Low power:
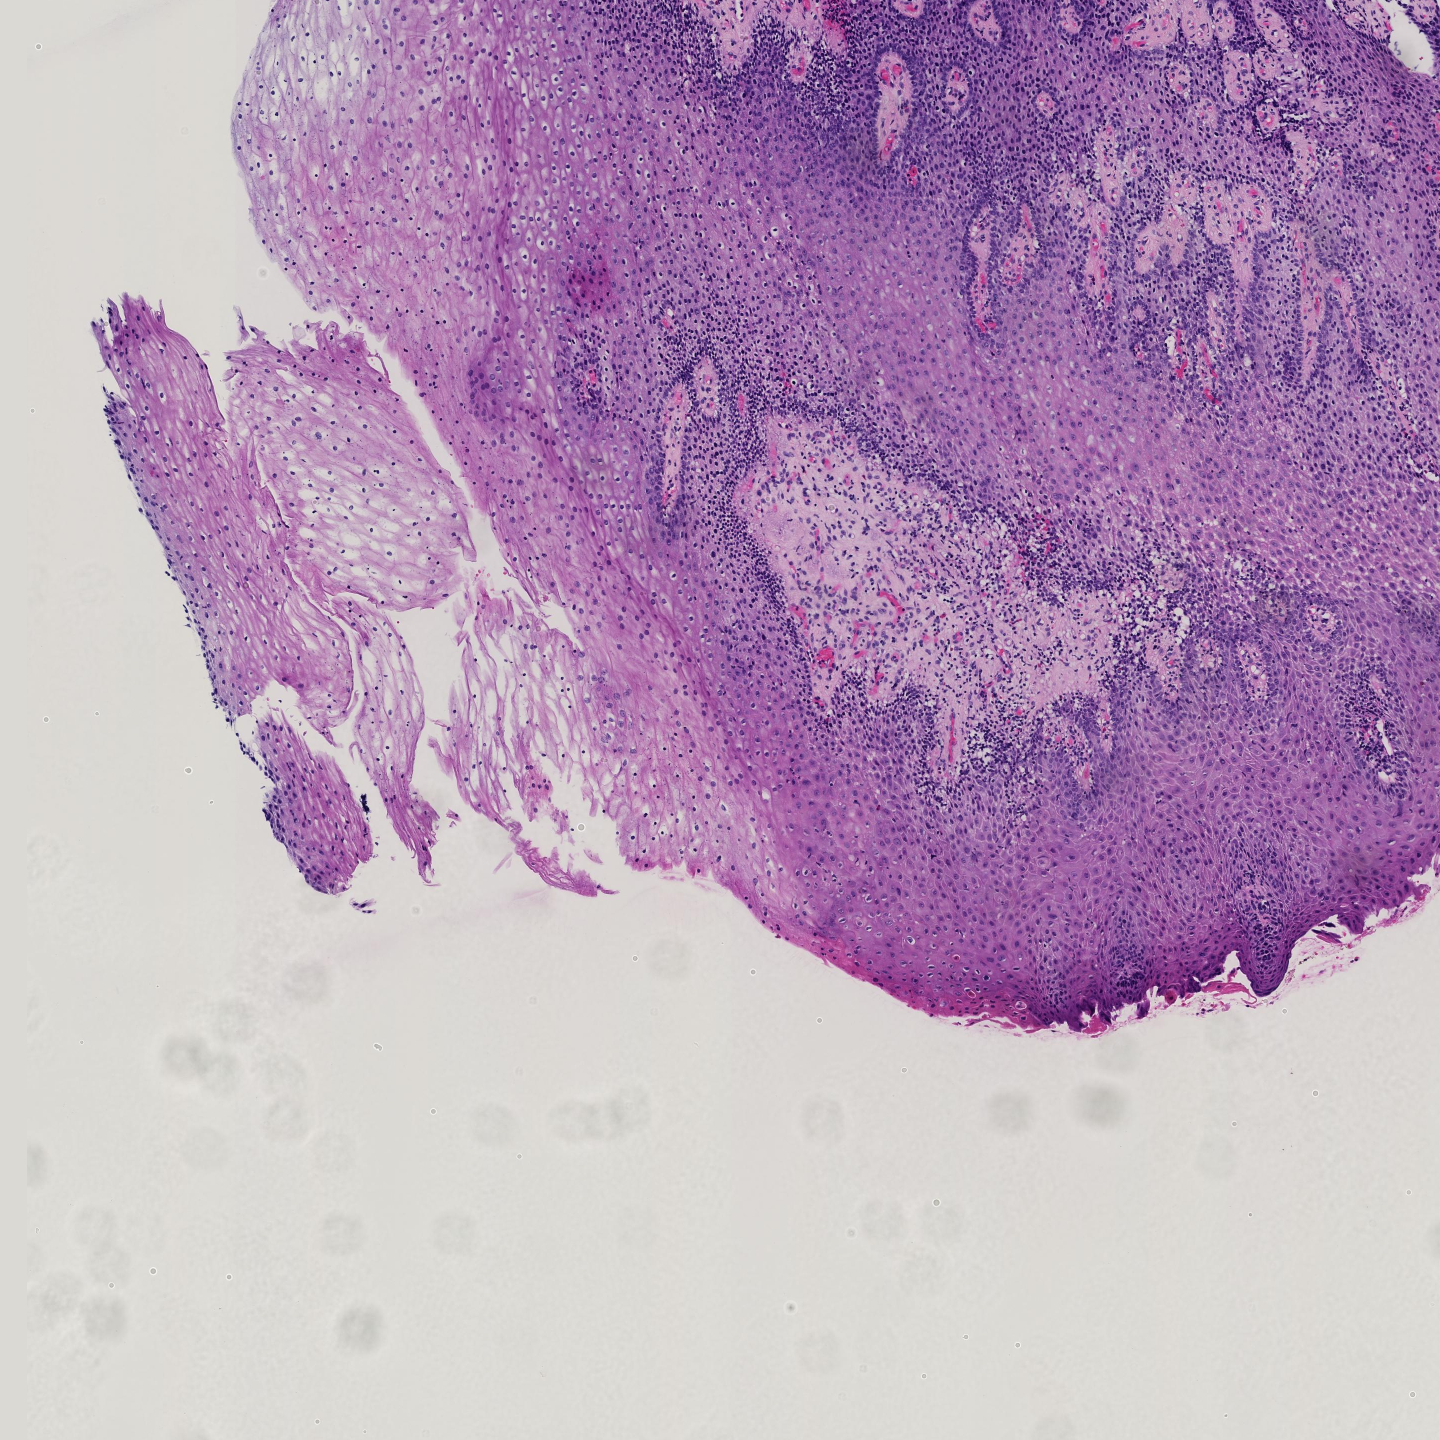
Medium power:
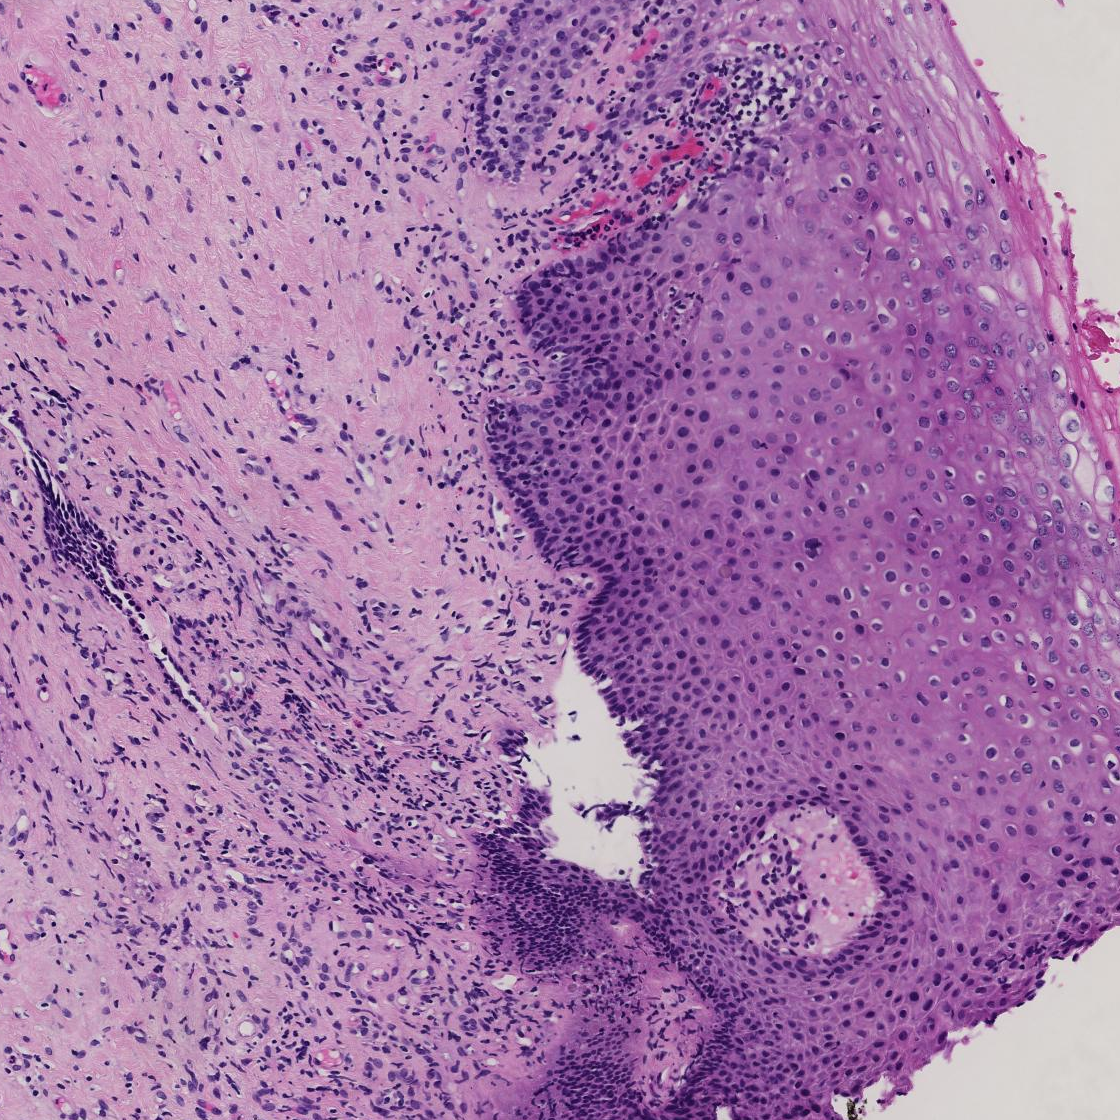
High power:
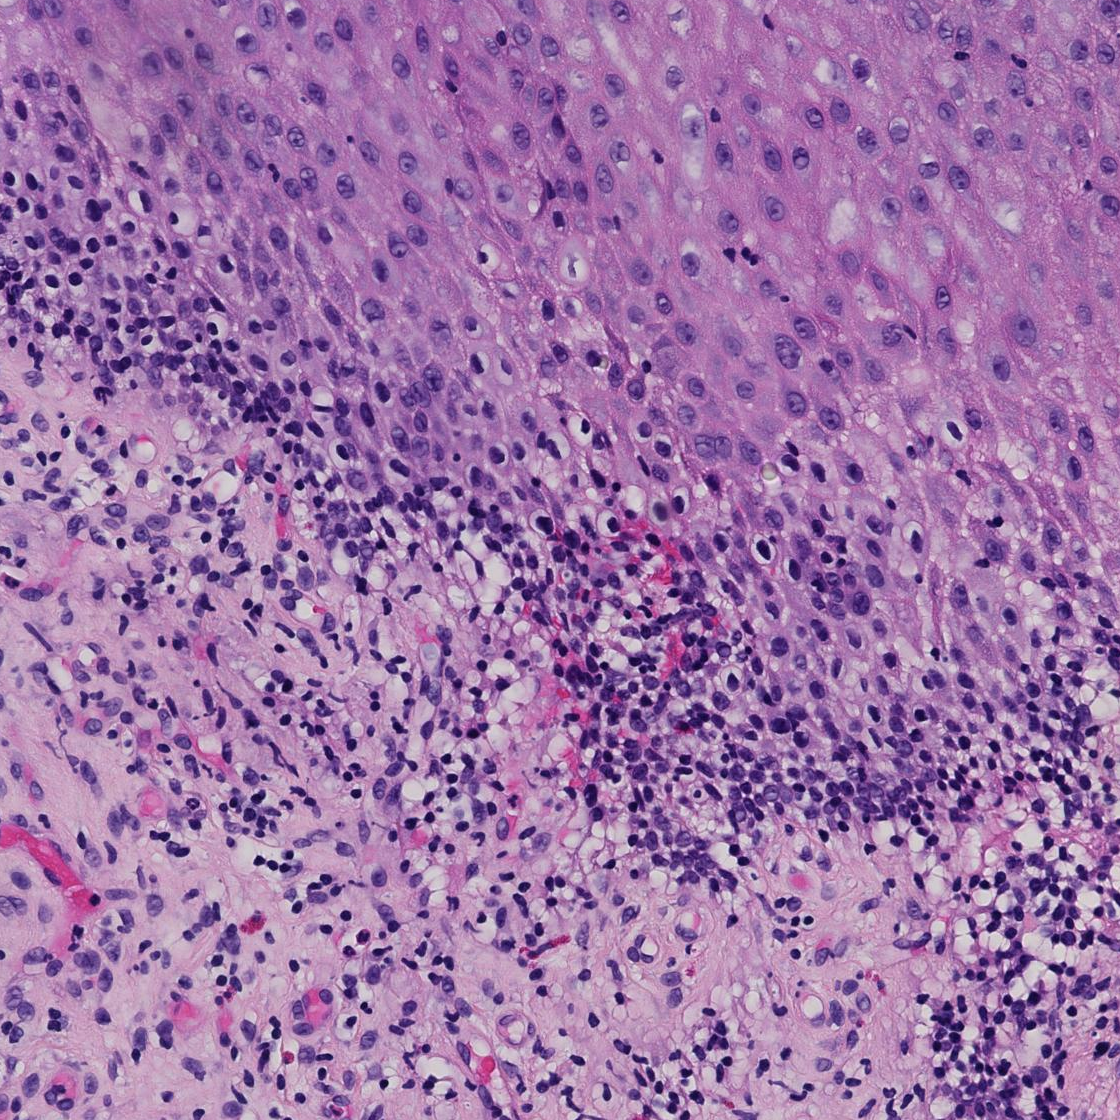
Cervical biopsy.
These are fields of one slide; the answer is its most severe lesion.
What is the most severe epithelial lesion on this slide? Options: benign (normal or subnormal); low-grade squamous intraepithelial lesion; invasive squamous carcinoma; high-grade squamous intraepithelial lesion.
Benign (normal or subnormal).